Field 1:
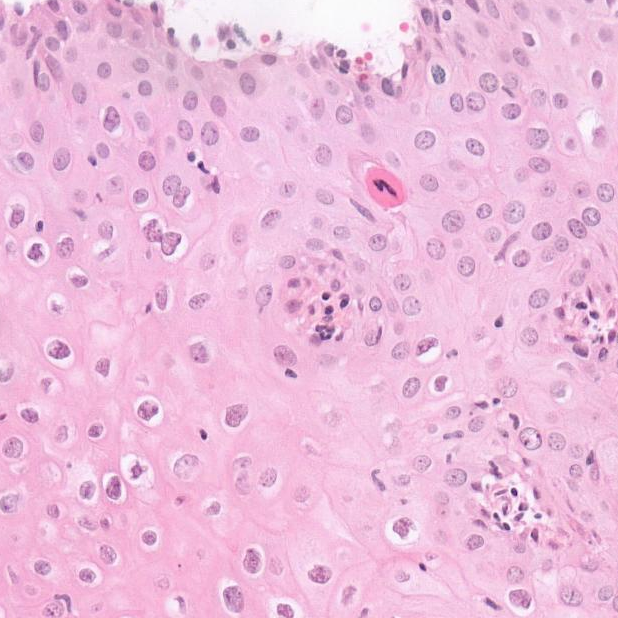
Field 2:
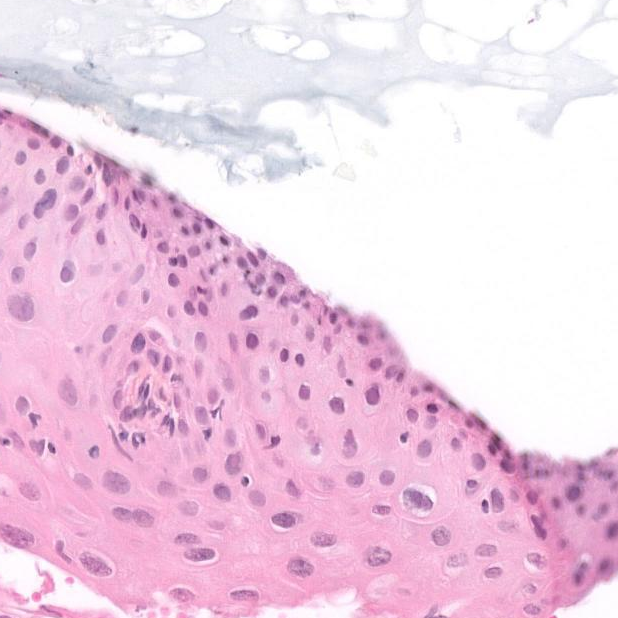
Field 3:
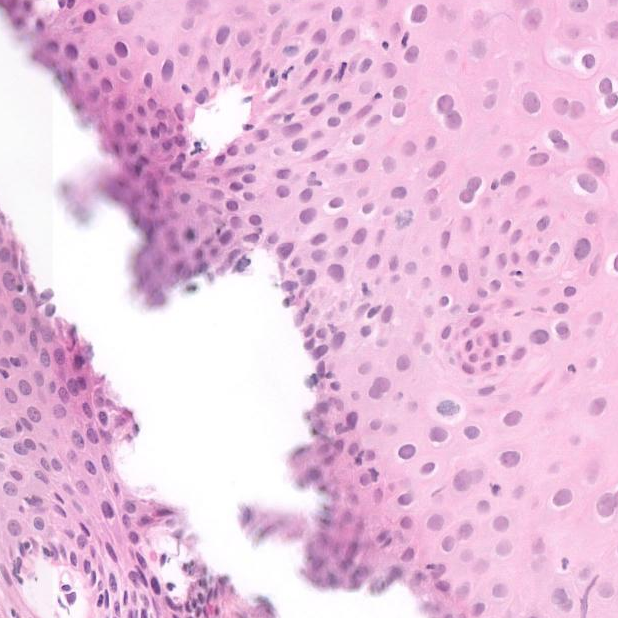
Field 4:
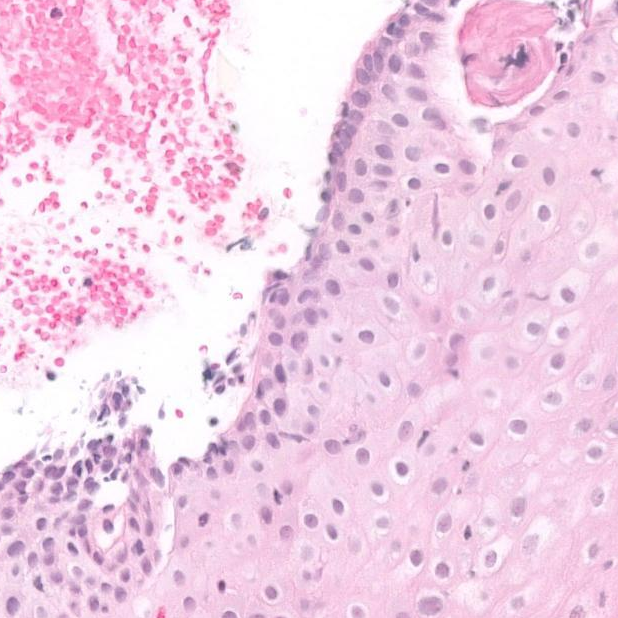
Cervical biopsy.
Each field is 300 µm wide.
Field 1: LSIL (low-grade squamous intraepithelial lesion).
Field 2: LSIL (low-grade squamous intraepithelial lesion).
Field 3: LSIL (low-grade squamous intraepithelial lesion).
Field 4: LSIL (low-grade squamous intraepithelial lesion).